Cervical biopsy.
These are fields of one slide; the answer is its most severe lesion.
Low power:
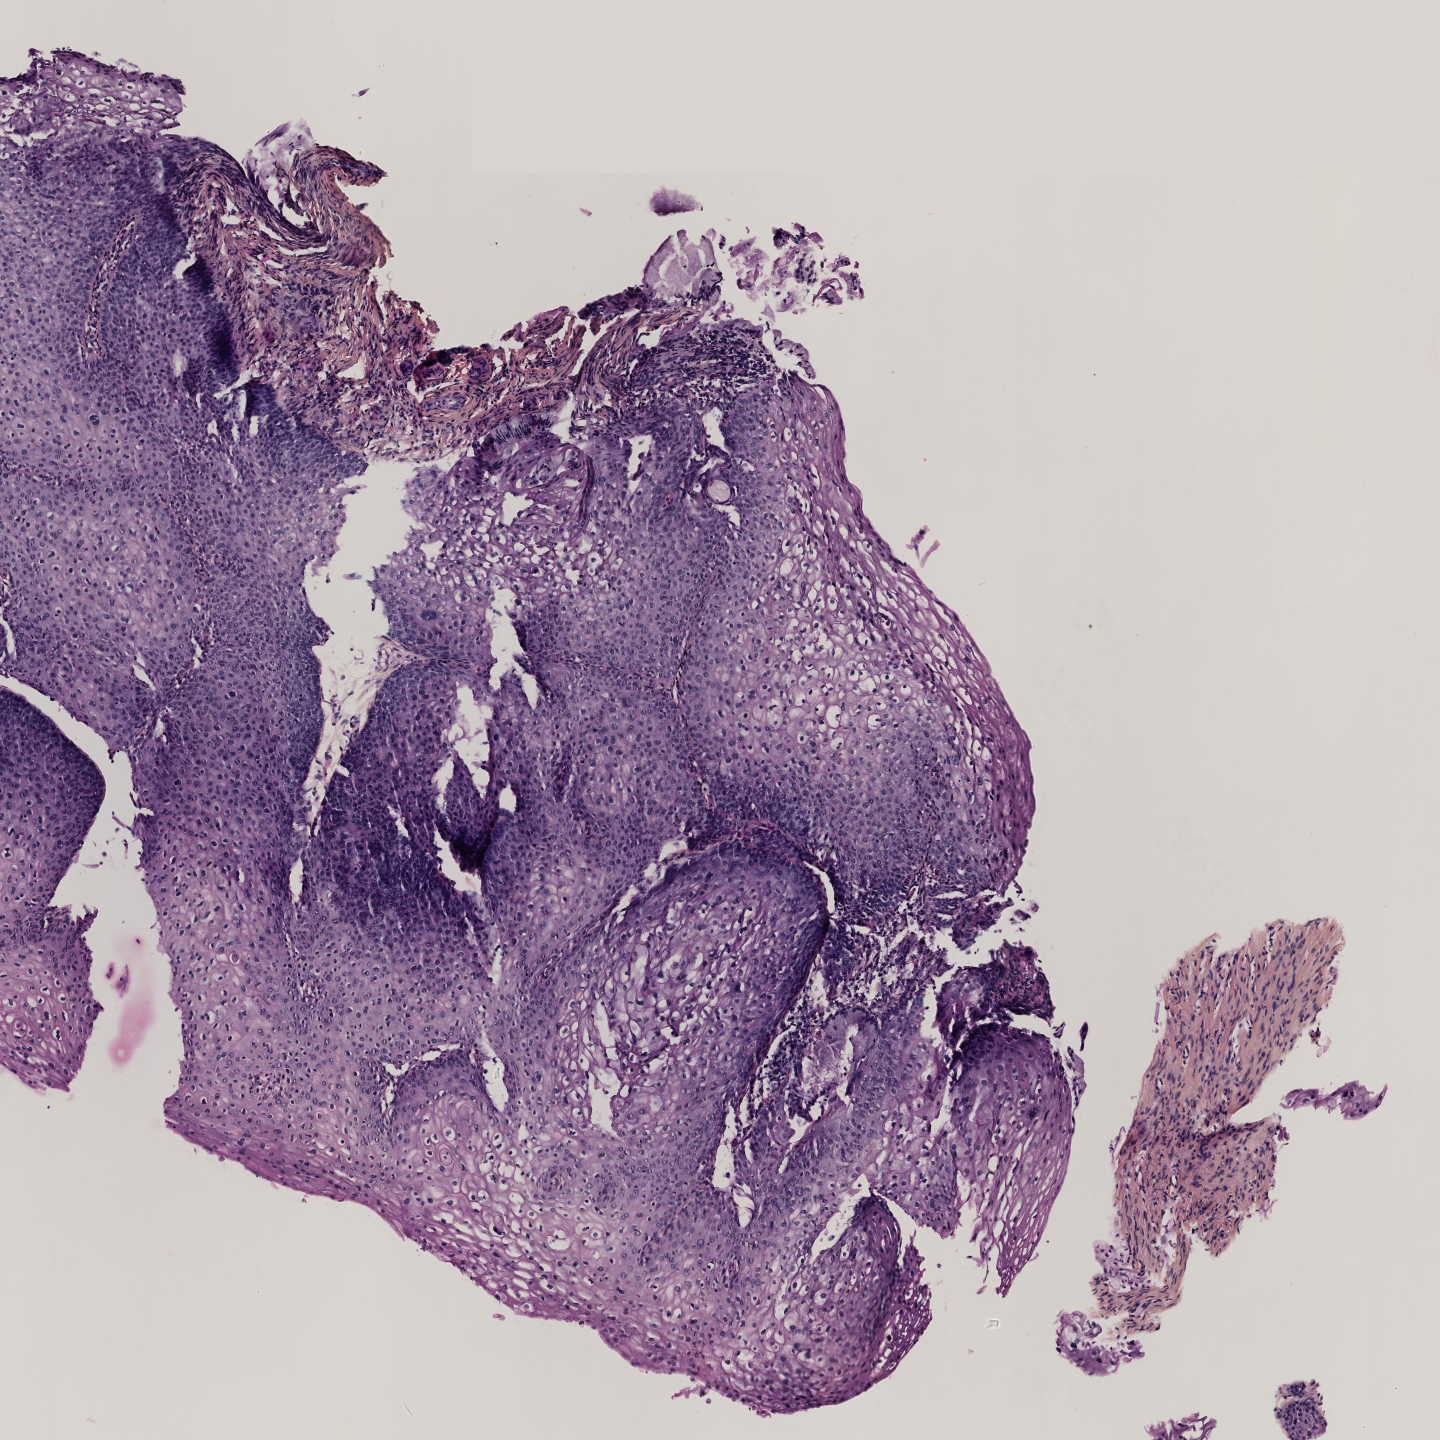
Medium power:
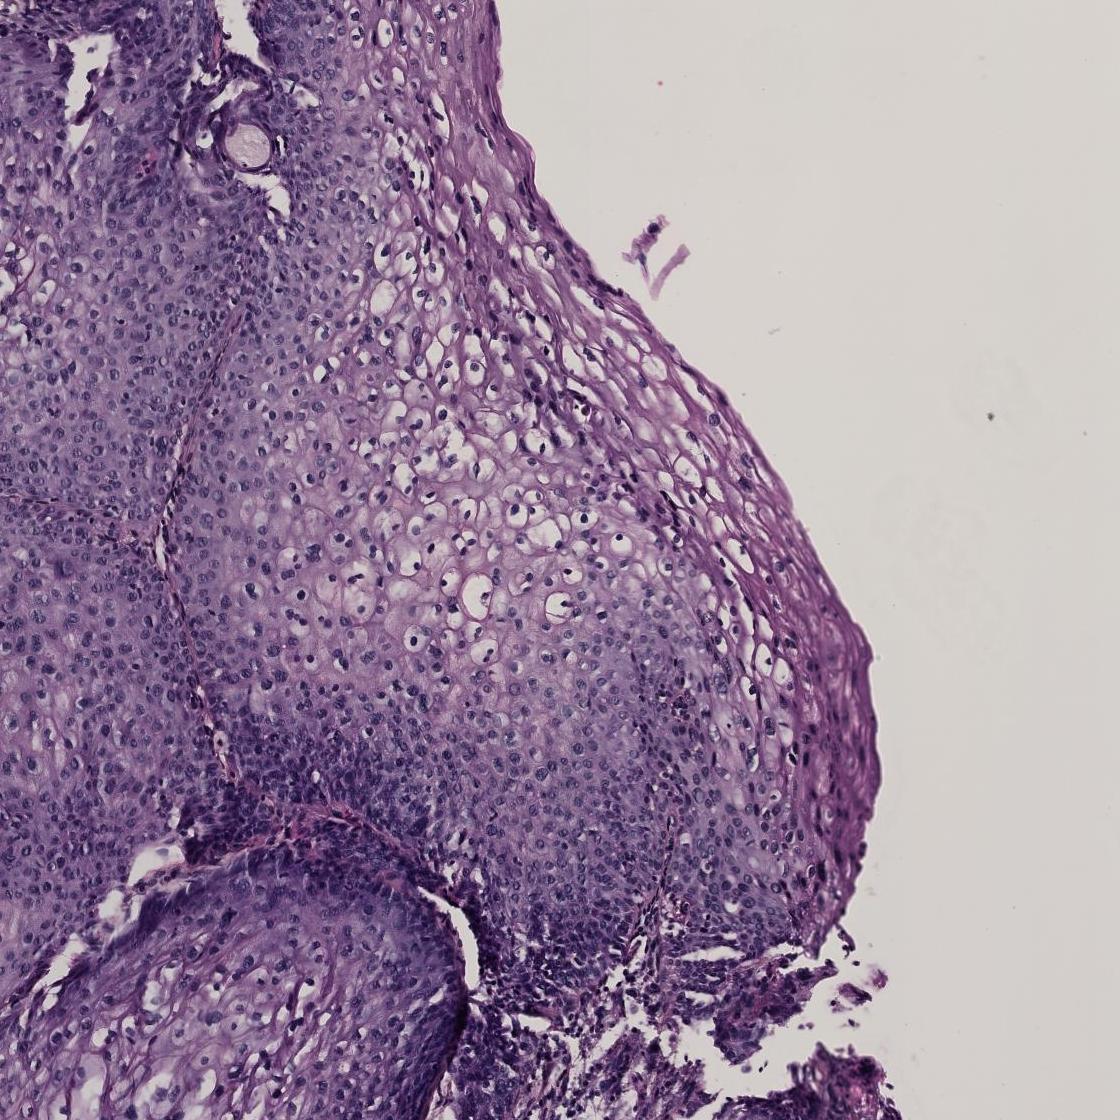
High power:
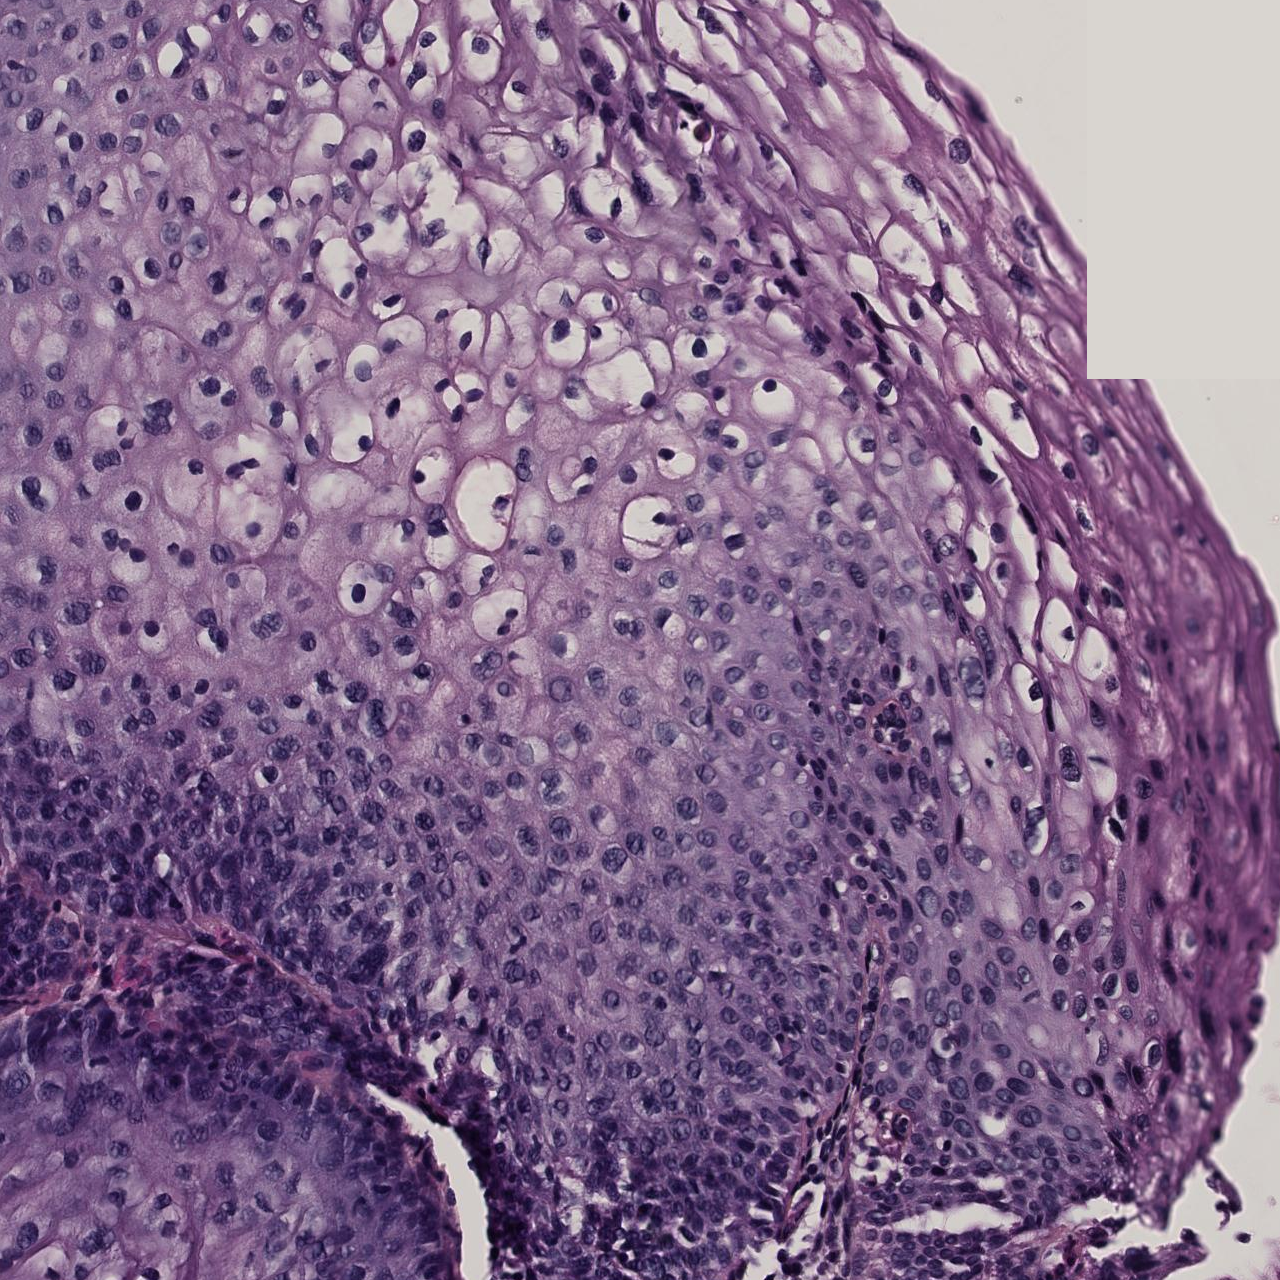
Low-grade squamous intraepithelial lesion.